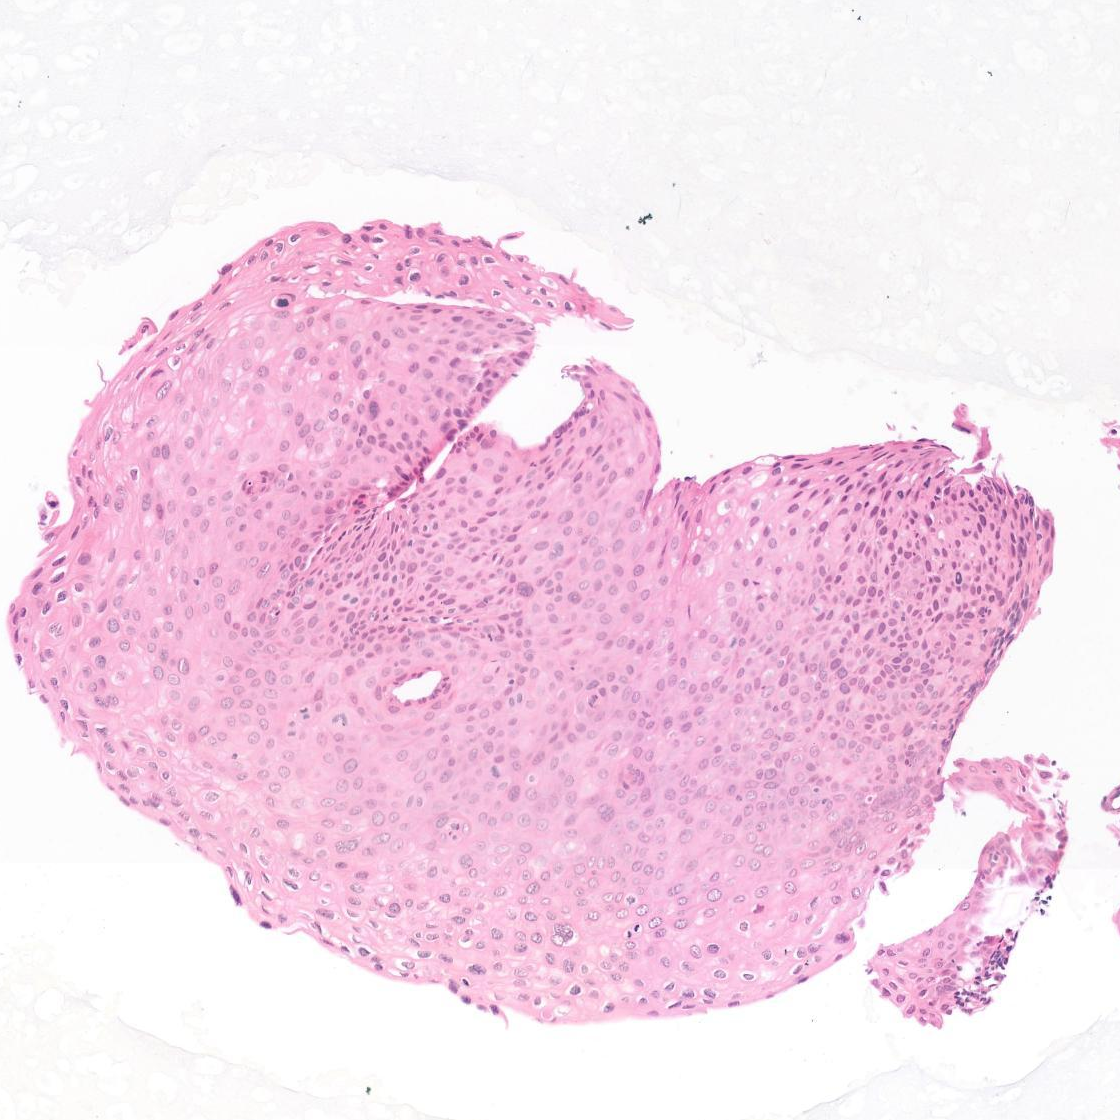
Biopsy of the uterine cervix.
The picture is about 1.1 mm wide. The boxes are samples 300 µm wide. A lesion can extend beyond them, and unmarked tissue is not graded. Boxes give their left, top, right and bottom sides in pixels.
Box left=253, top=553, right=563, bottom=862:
HSIL (high-grade squamous intraepithelial lesion).
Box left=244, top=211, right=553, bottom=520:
HSIL (high-grade squamous intraepithelial lesion).
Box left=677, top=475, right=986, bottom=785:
HSIL (high-grade squamous intraepithelial lesion).